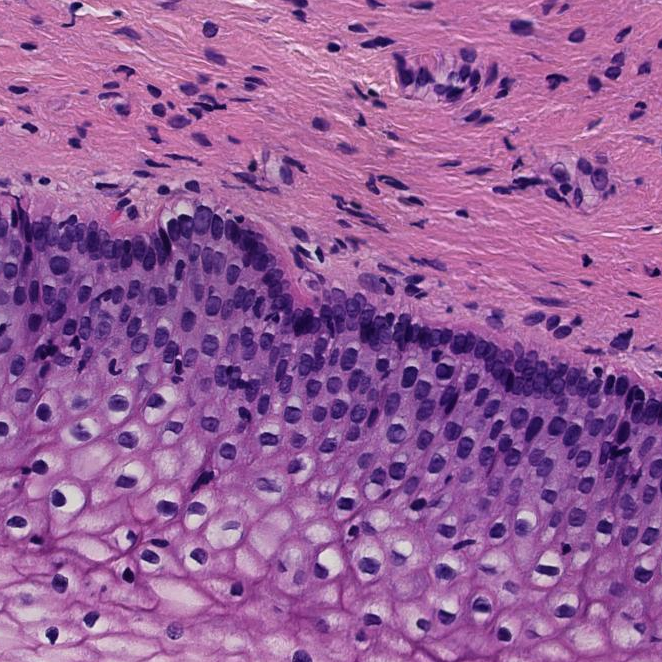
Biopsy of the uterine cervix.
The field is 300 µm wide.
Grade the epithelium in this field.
Benign.